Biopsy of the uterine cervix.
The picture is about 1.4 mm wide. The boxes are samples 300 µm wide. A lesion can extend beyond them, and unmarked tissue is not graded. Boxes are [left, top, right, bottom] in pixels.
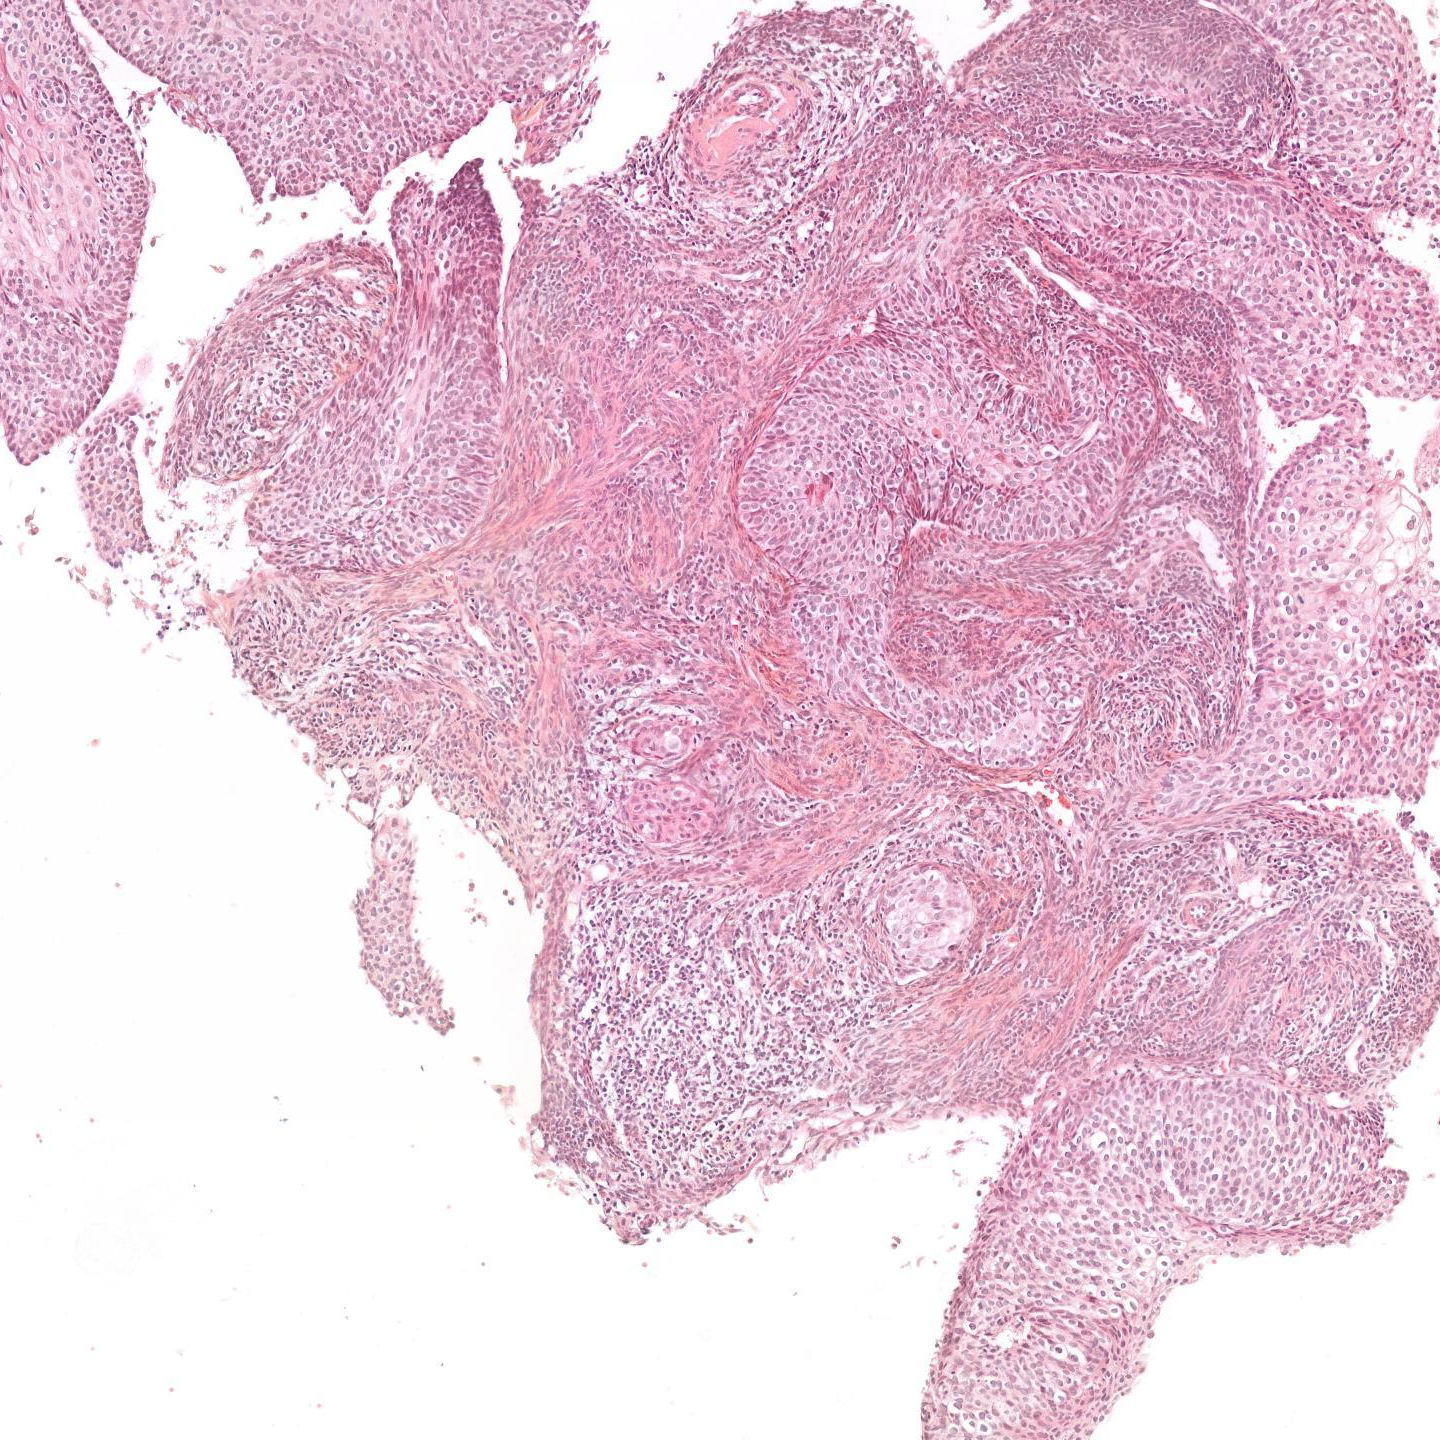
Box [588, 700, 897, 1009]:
Invasive squamous carcinoma.
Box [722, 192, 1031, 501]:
Invasive squamous carcinoma.